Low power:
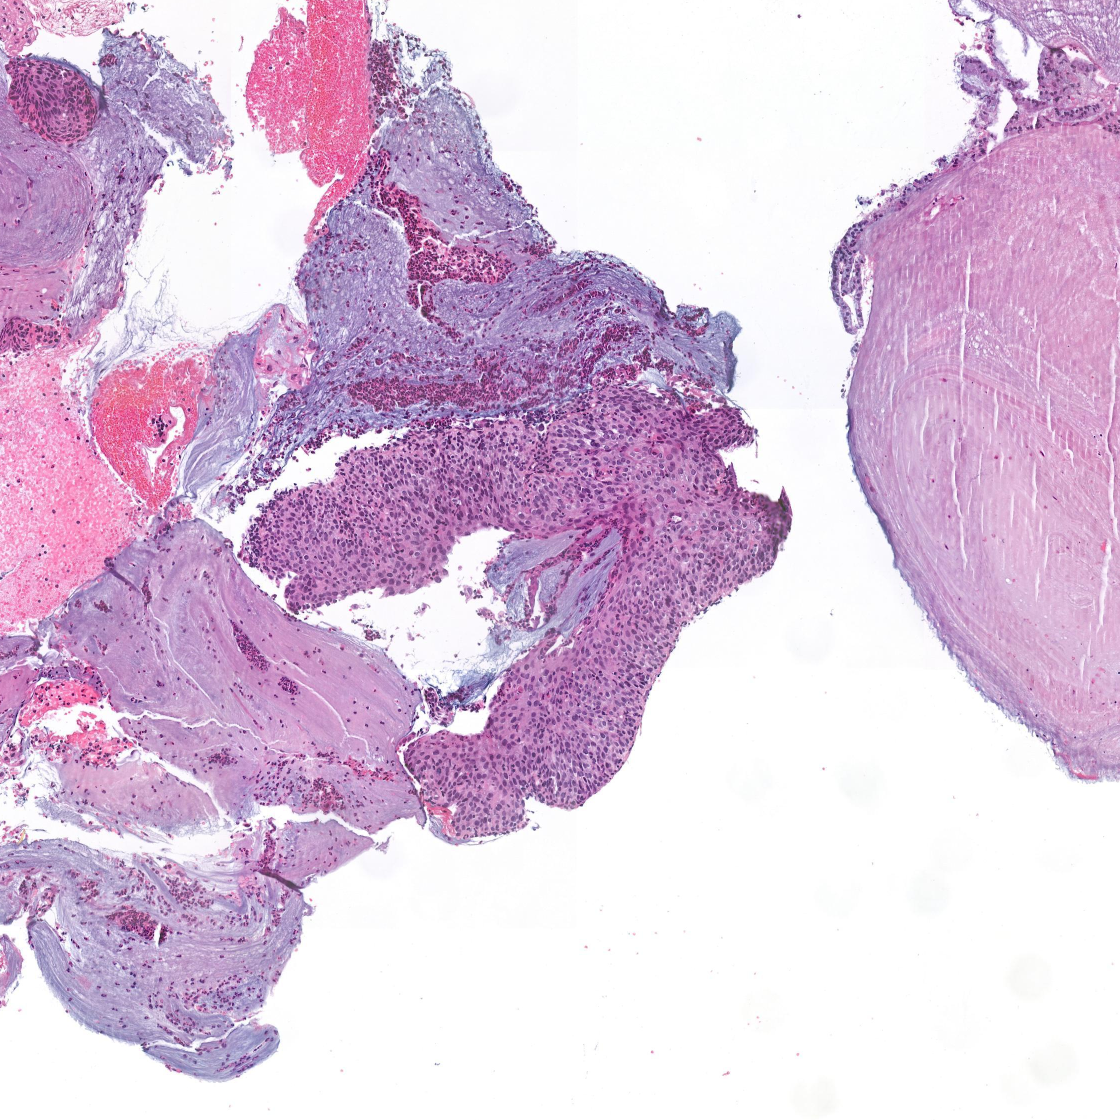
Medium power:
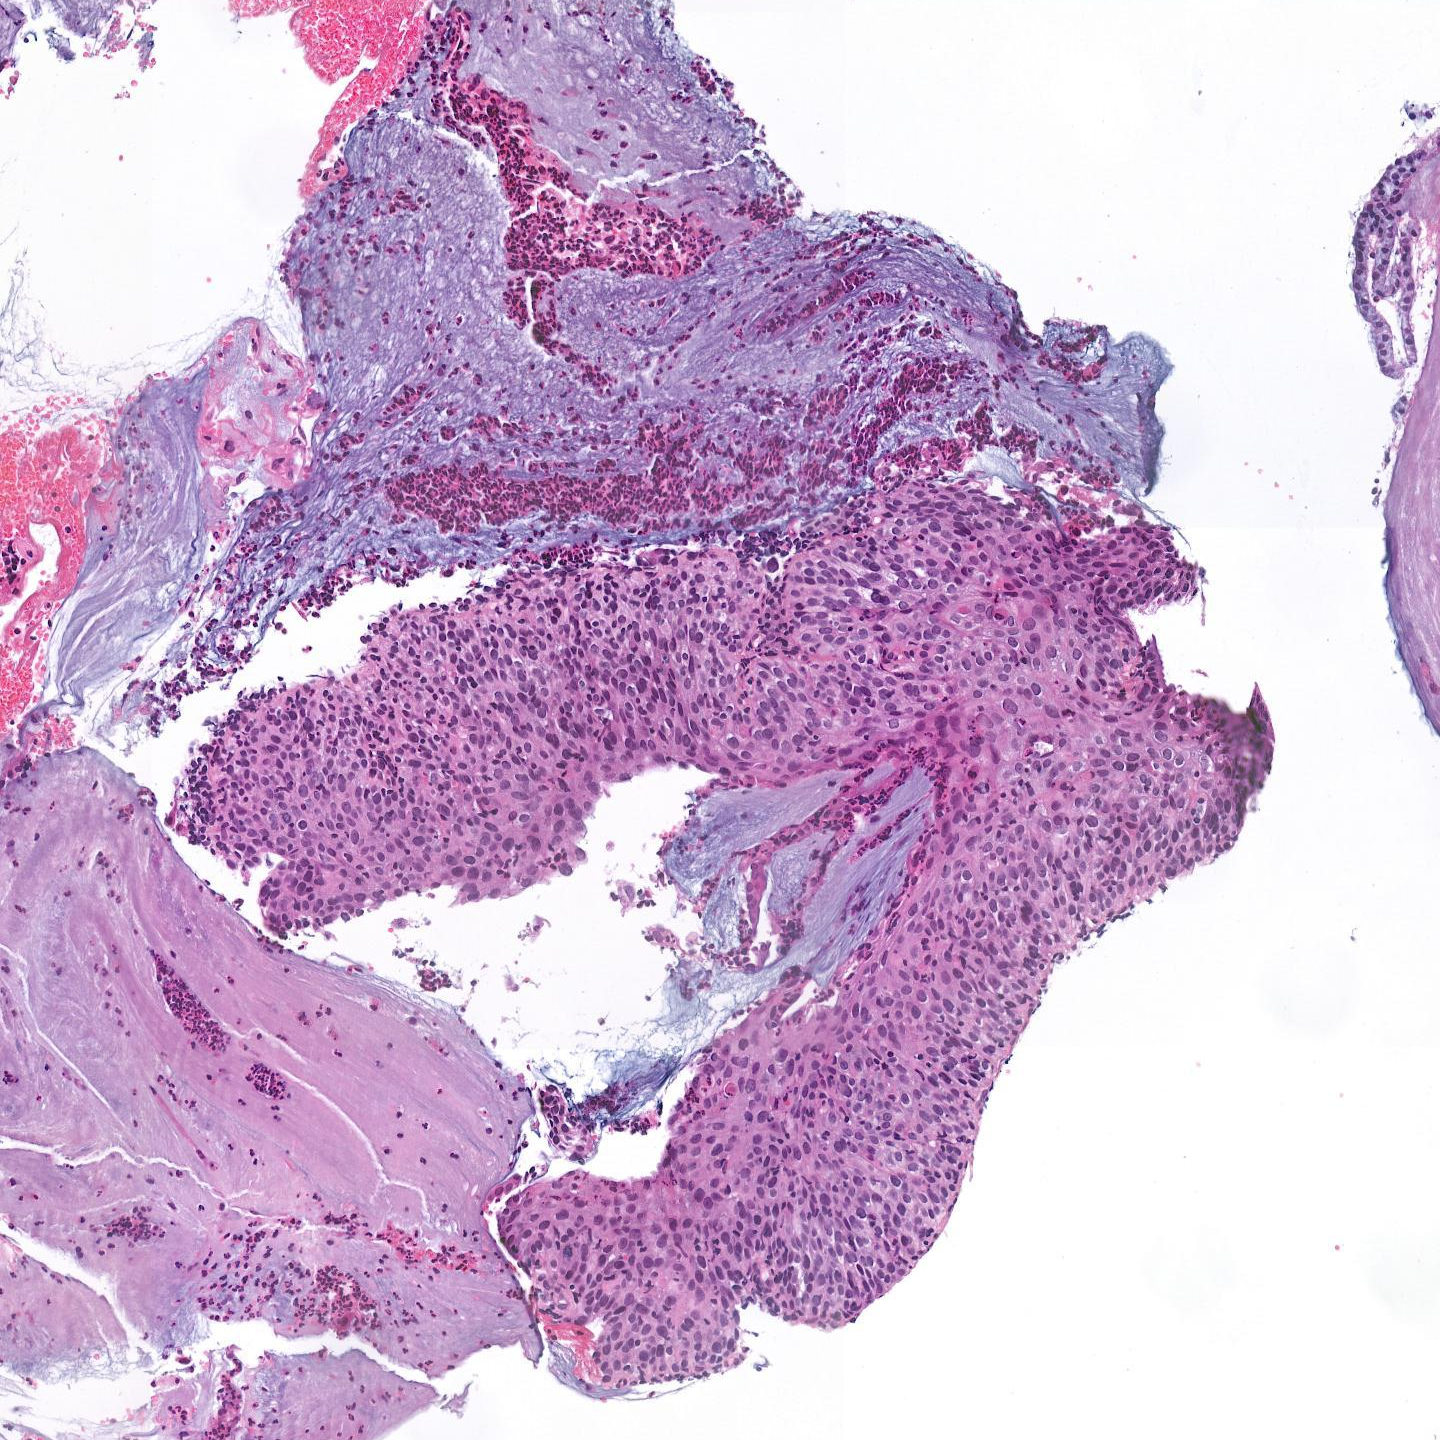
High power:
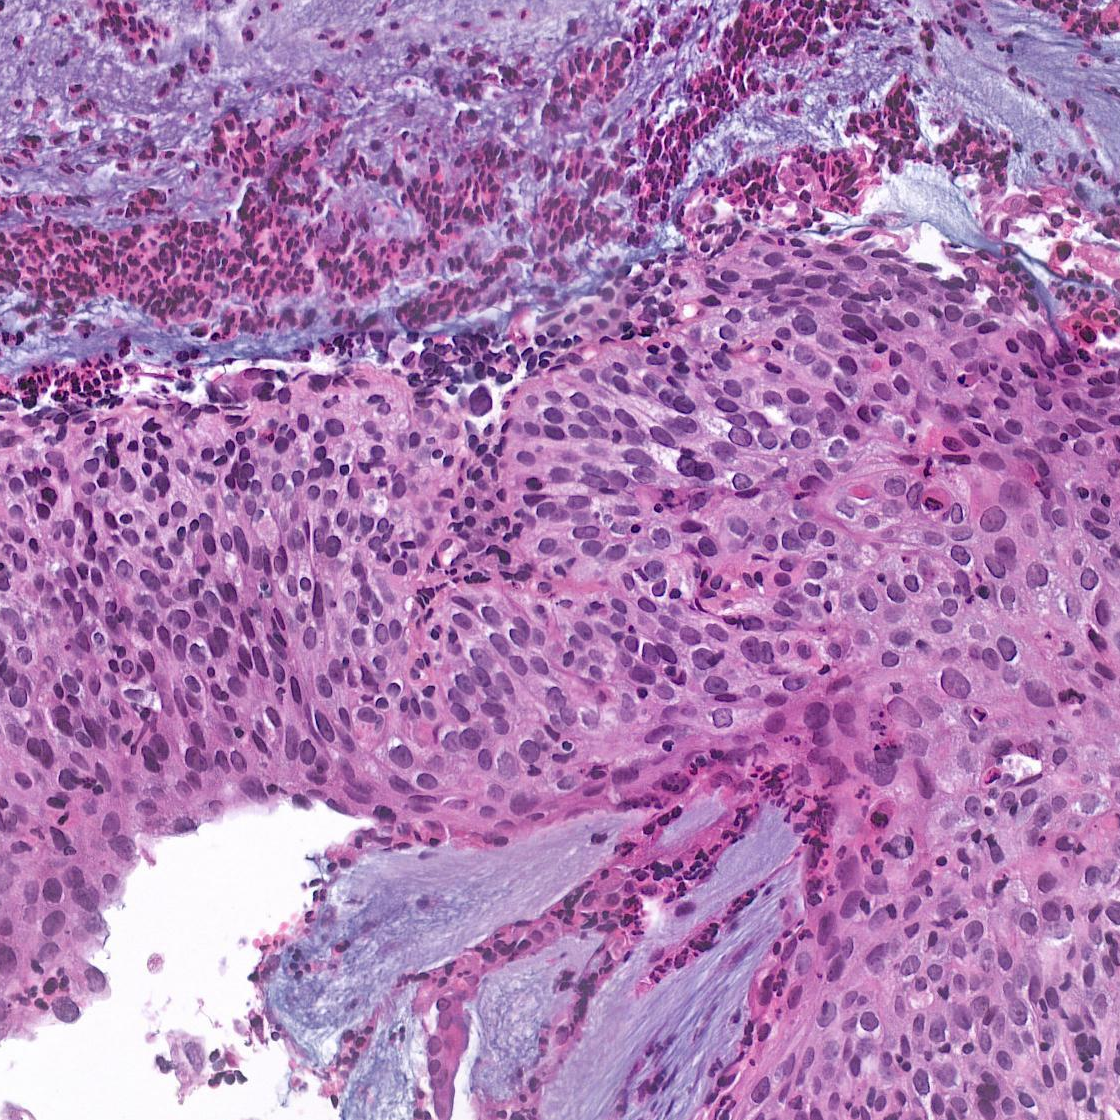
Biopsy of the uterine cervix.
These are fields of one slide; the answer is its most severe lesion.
HSIL (high-grade squamous intraepithelial lesion).